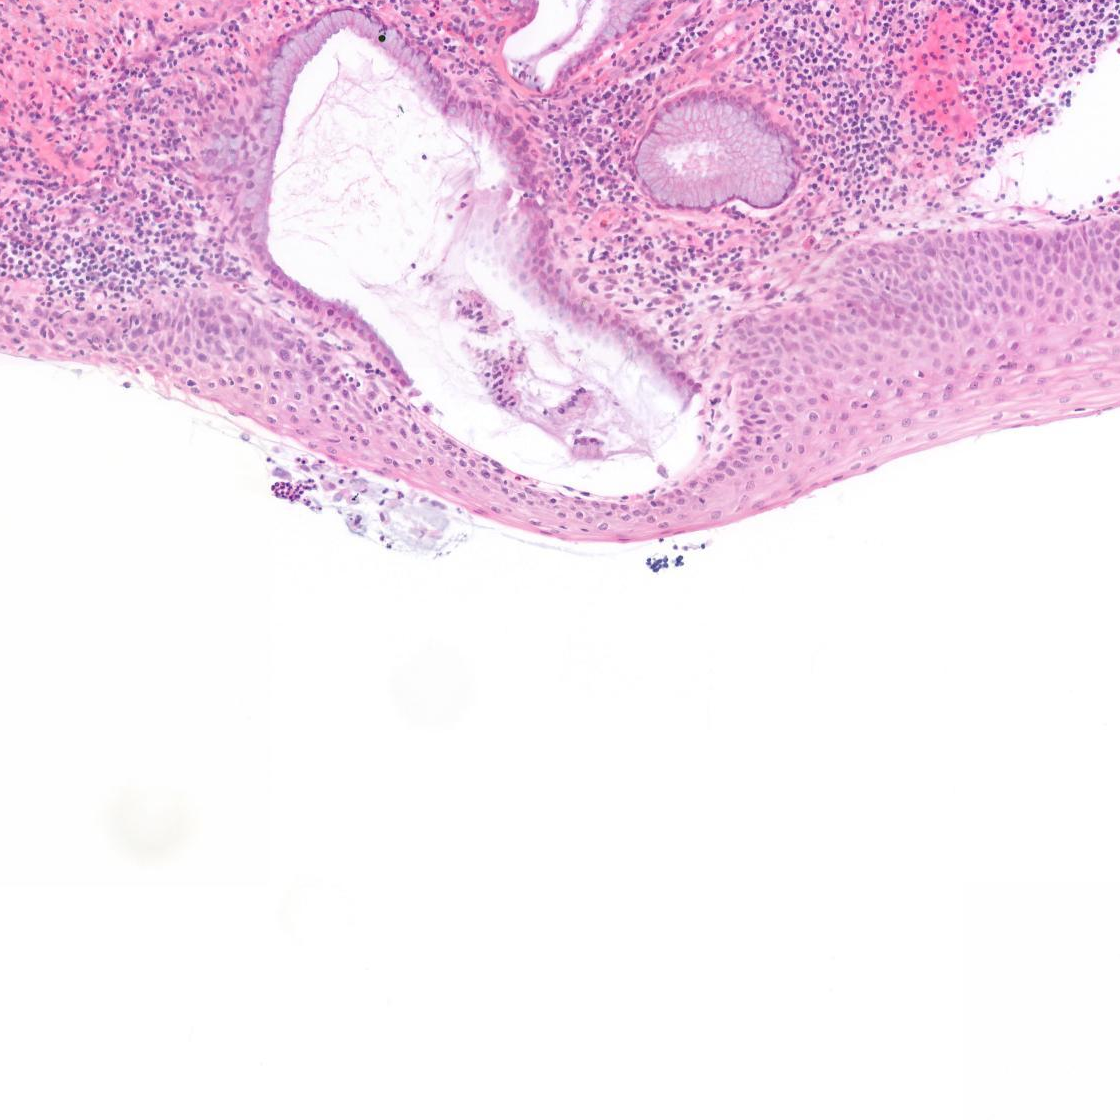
Biopsy of the uterine cervix.
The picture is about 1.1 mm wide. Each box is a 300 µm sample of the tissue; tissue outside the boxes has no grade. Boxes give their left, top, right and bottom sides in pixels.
Benign (normal or subnormal): left=49, top=207, right=359, bottom=516; left=743, top=209, right=1053, bottom=518